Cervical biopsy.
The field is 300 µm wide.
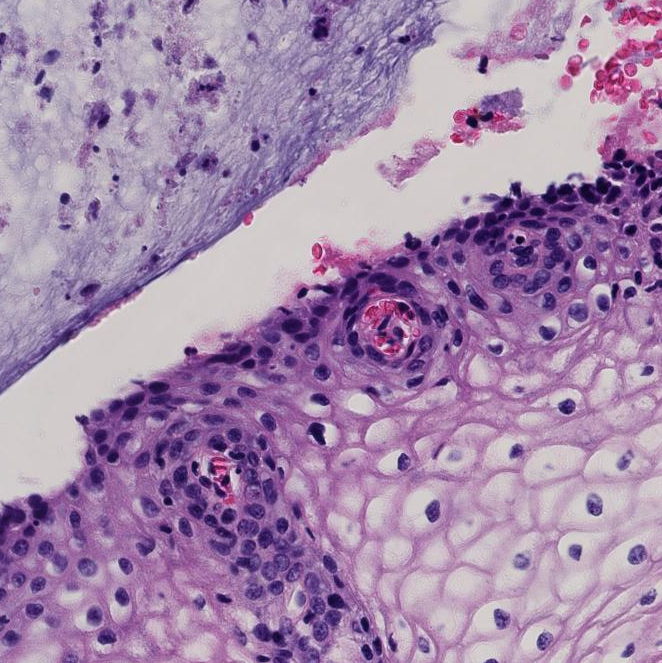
Benign (normal or subnormal).